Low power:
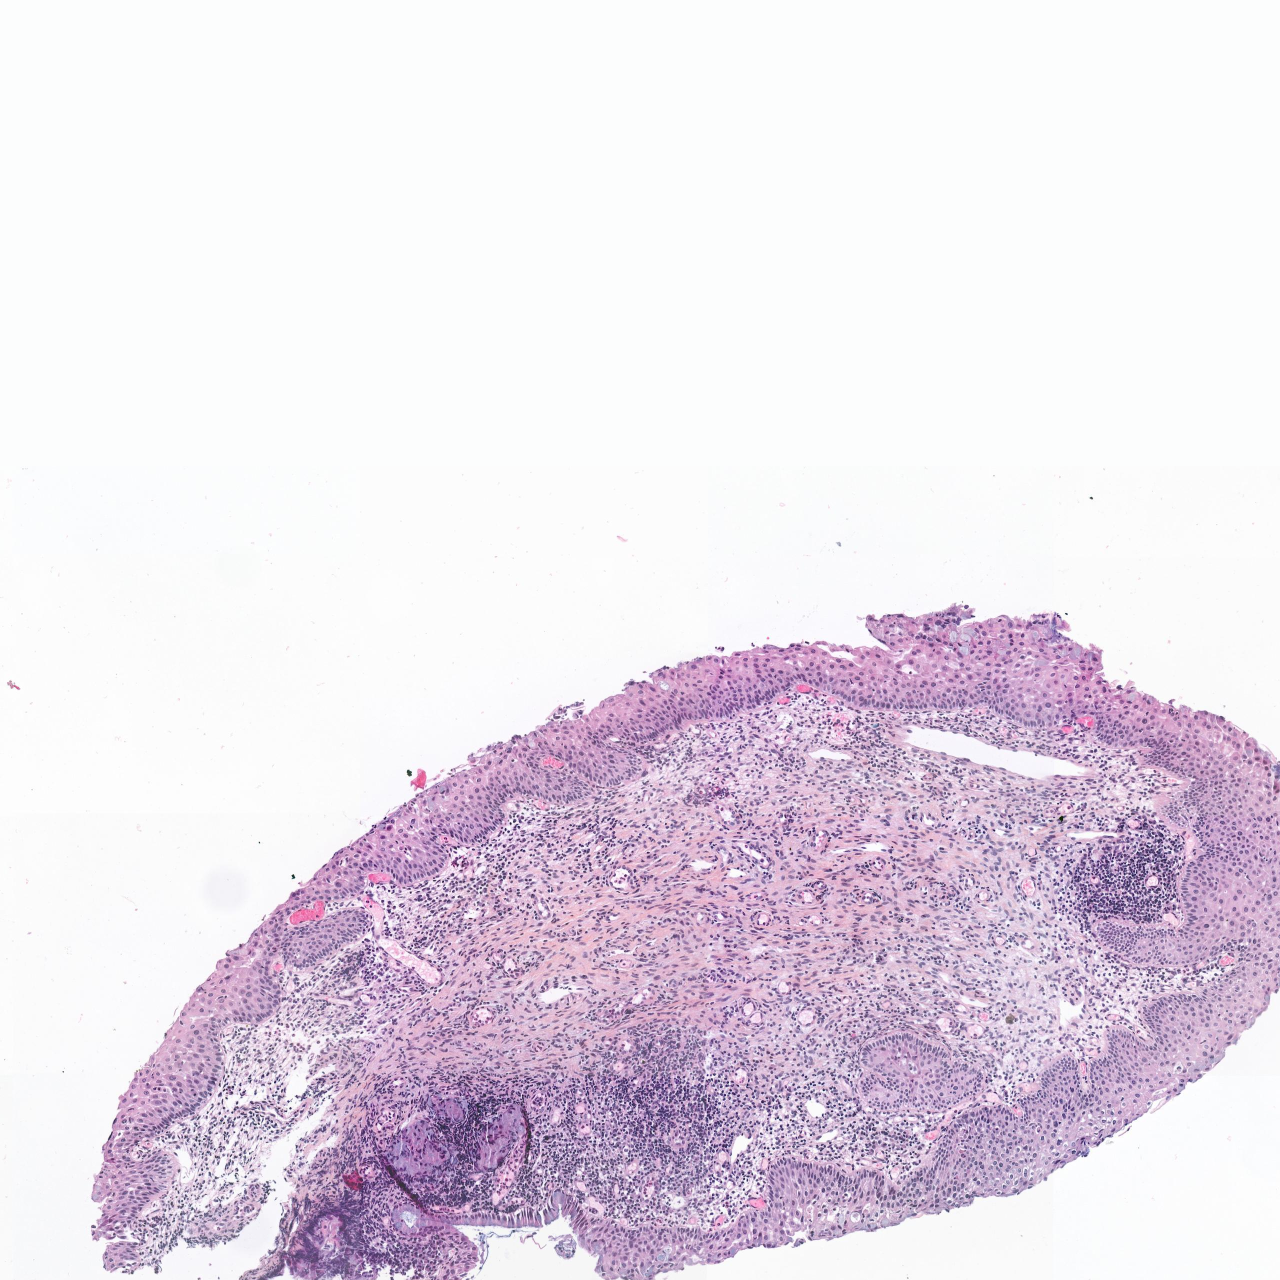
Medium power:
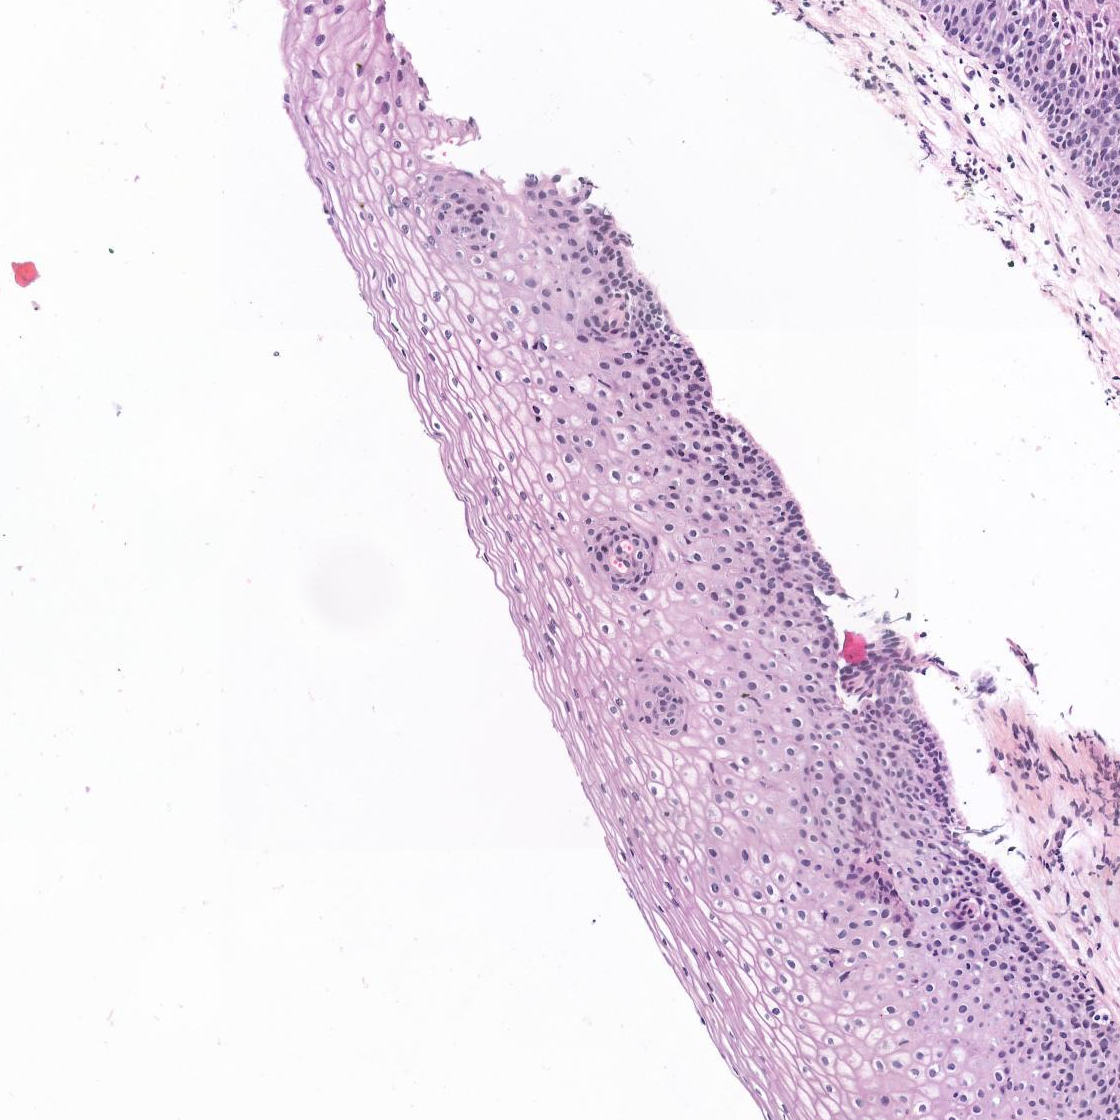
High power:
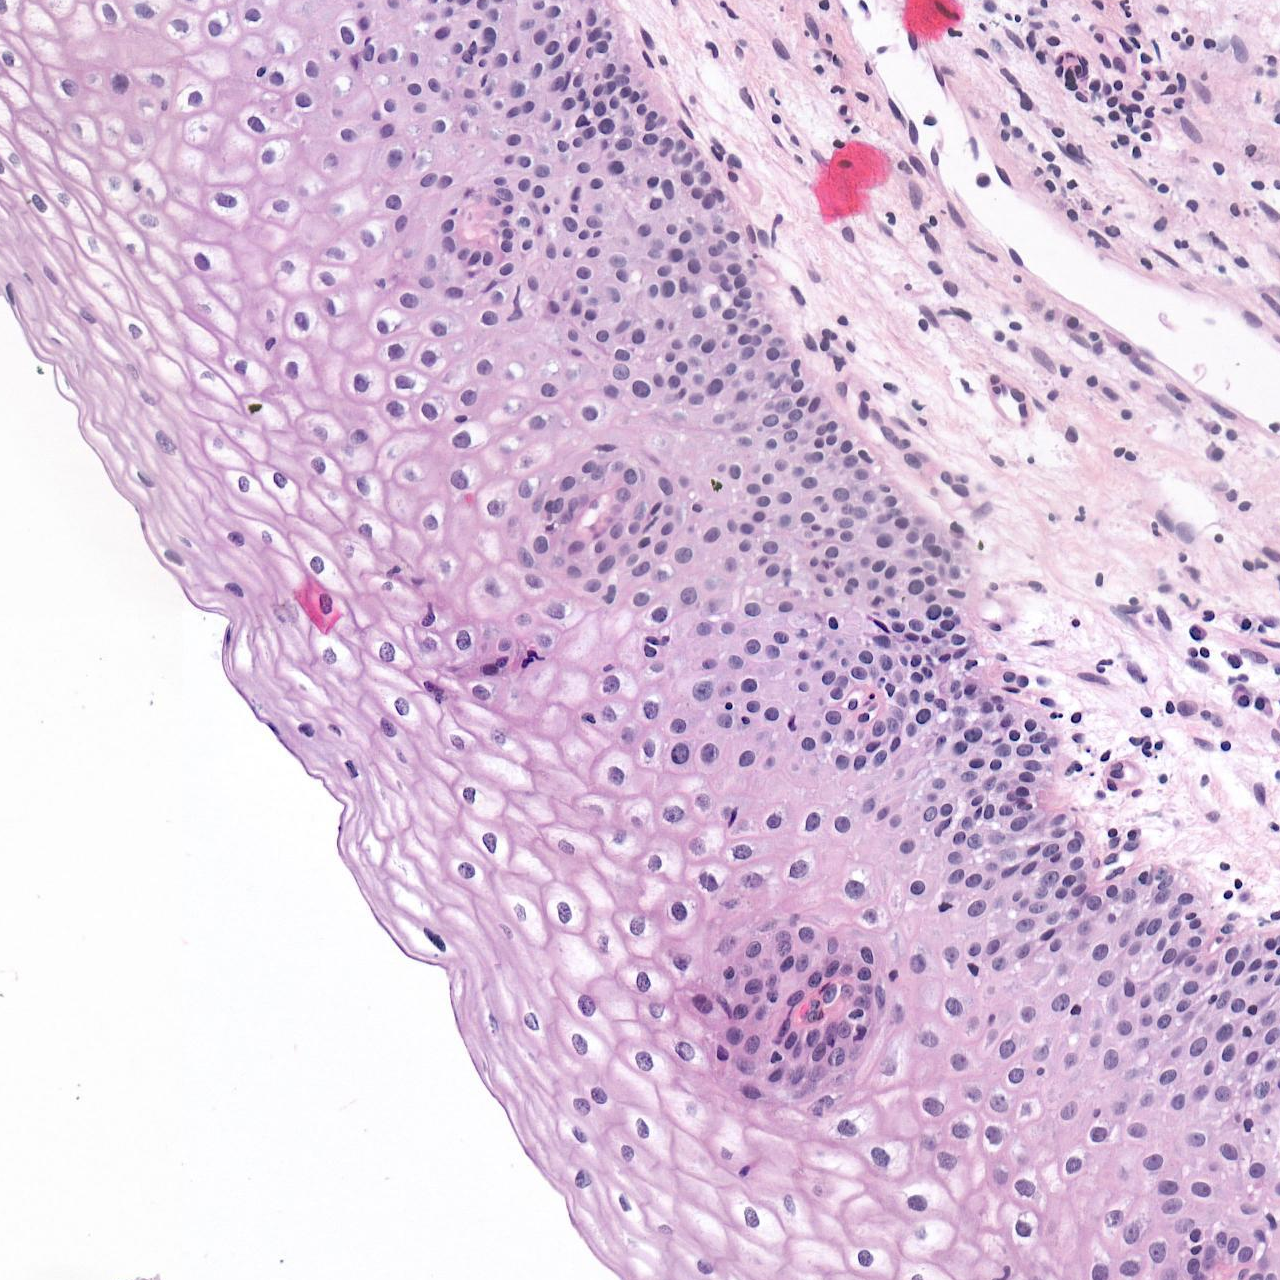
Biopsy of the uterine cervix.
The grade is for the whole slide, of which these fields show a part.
Slide grade: benign (normal or subnormal).